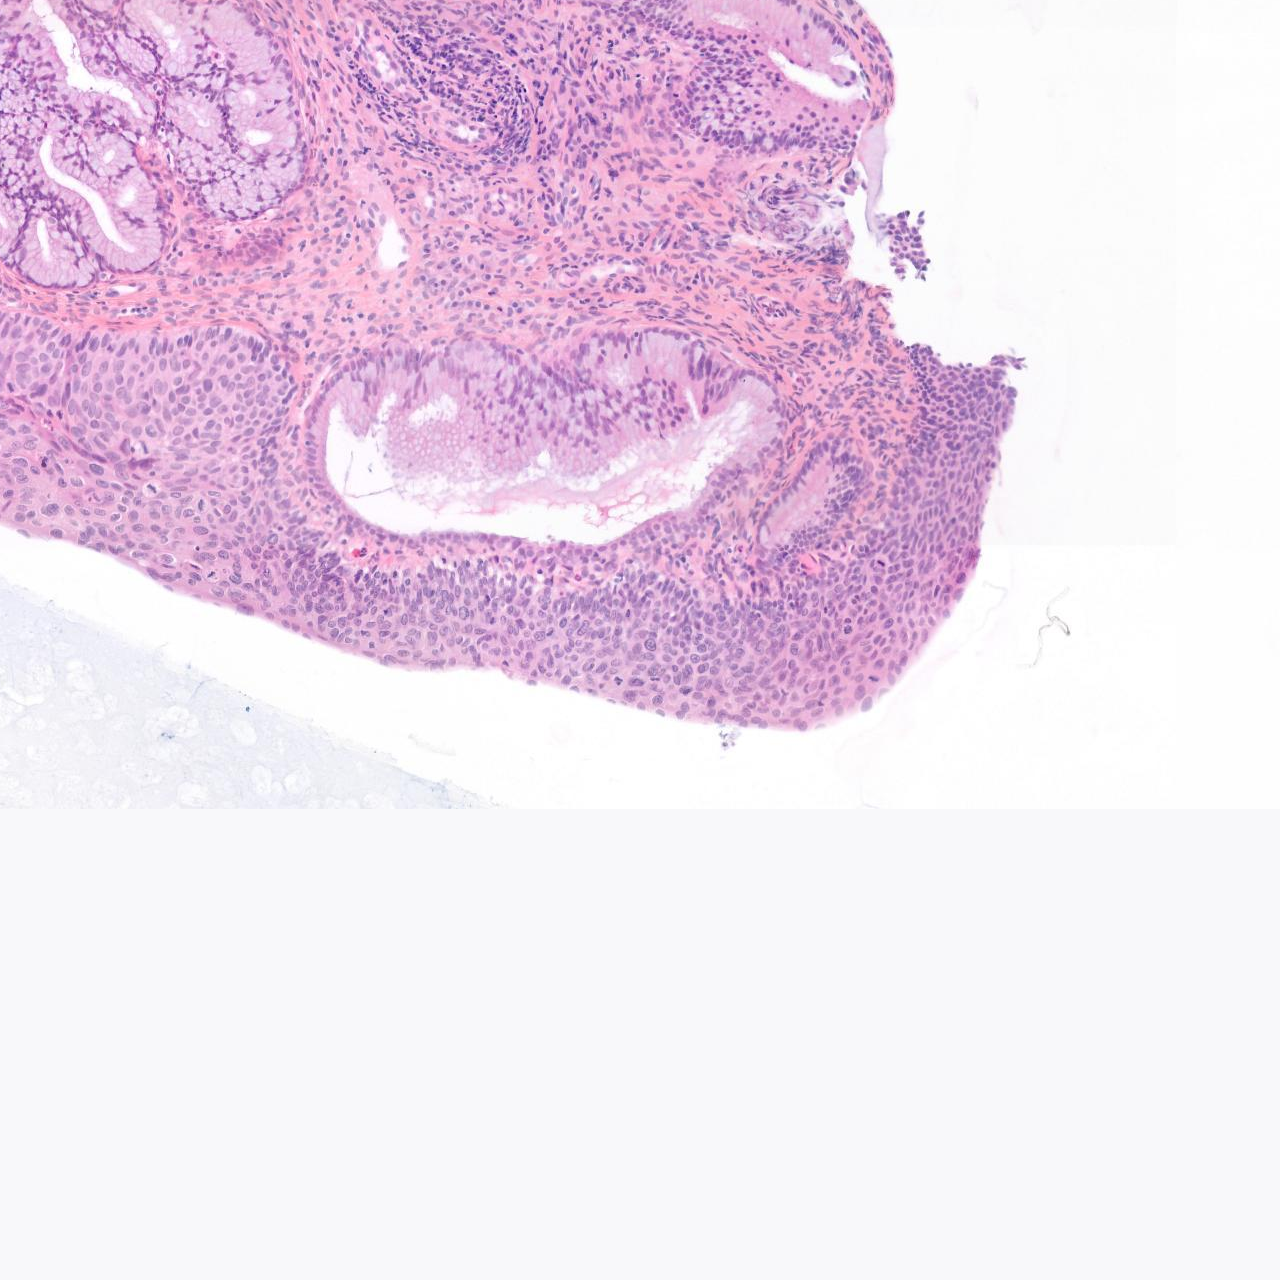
Cervical biopsy.
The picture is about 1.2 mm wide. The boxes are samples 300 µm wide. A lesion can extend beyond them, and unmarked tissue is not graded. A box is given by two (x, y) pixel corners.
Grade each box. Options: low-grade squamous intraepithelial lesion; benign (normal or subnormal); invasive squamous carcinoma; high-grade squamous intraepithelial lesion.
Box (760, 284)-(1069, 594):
High-grade squamous intraepithelial lesion.
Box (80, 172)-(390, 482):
High-grade squamous intraepithelial lesion.
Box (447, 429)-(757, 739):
High-grade squamous intraepithelial lesion.